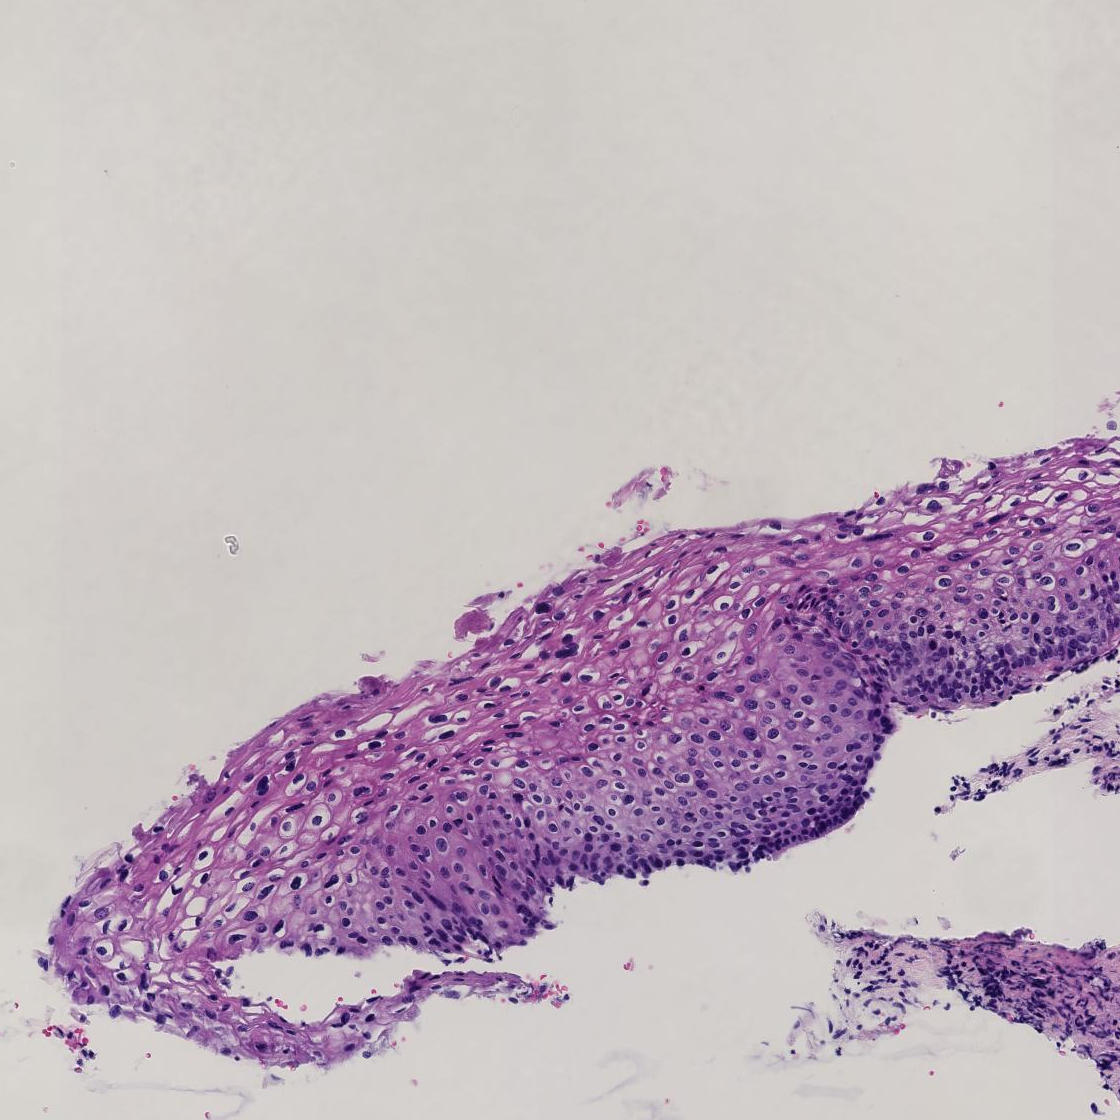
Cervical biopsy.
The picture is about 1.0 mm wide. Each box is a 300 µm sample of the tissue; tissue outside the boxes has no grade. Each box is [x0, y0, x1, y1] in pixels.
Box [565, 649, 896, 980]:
Low-grade squamous intraepithelial lesion.
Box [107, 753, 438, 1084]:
Low-grade squamous intraepithelial lesion.